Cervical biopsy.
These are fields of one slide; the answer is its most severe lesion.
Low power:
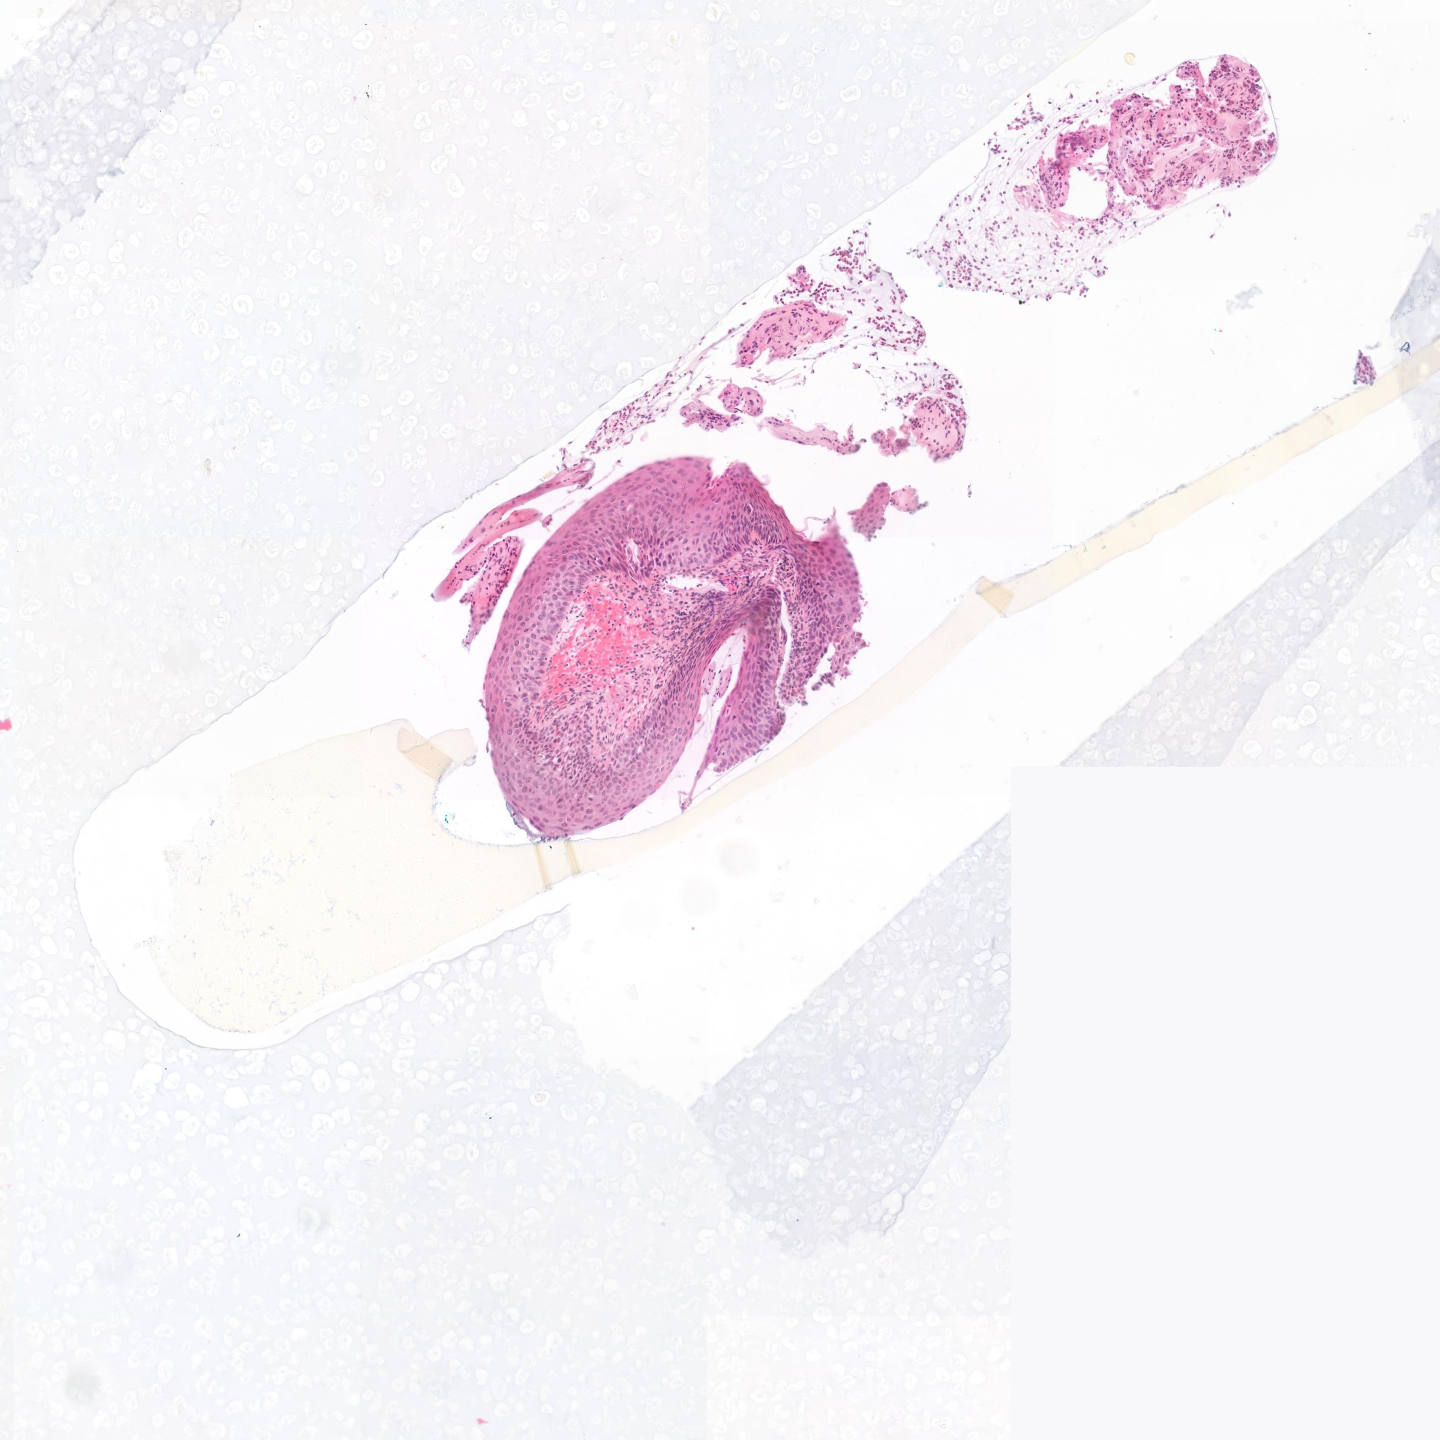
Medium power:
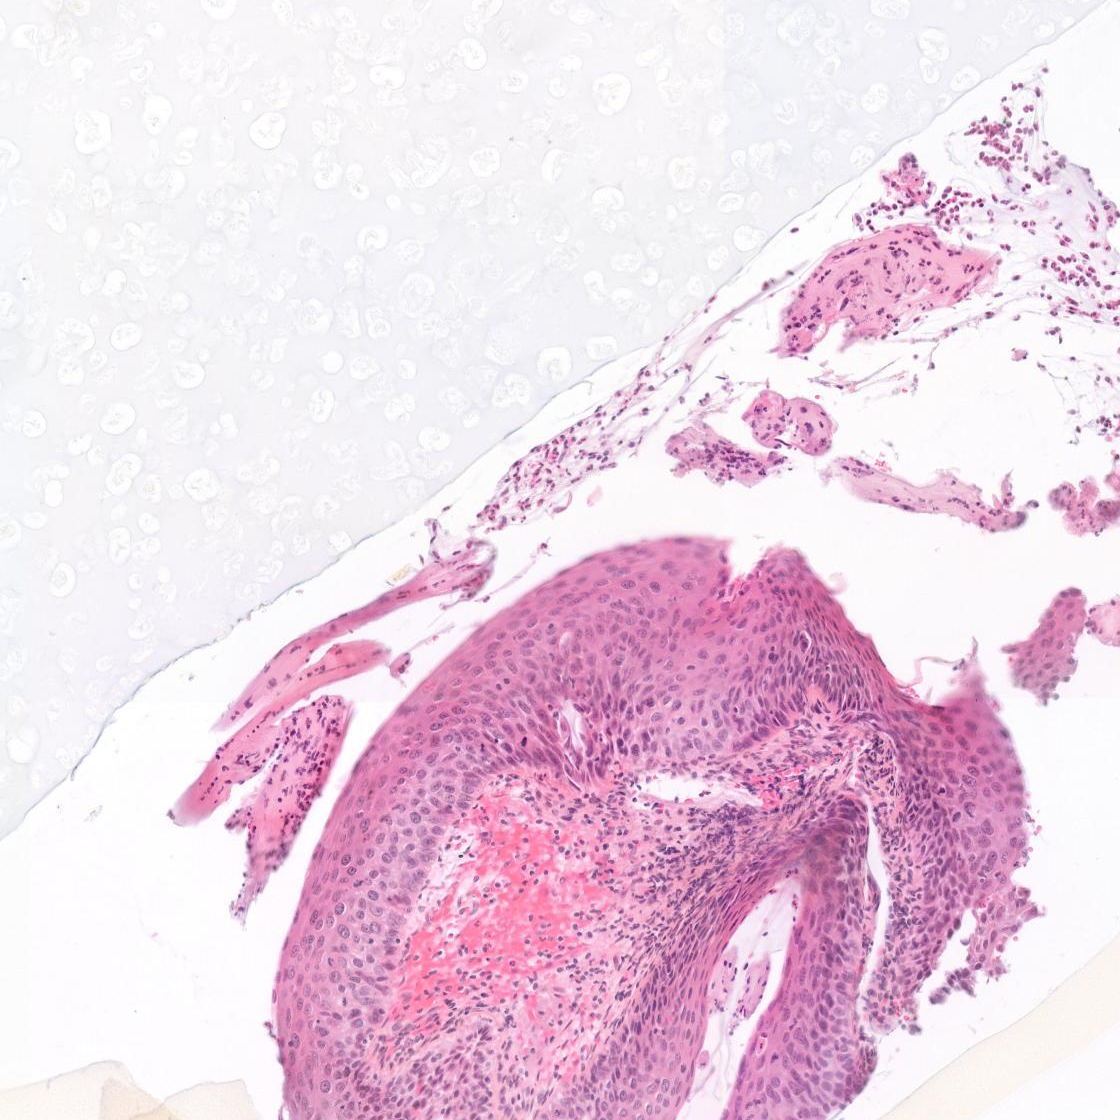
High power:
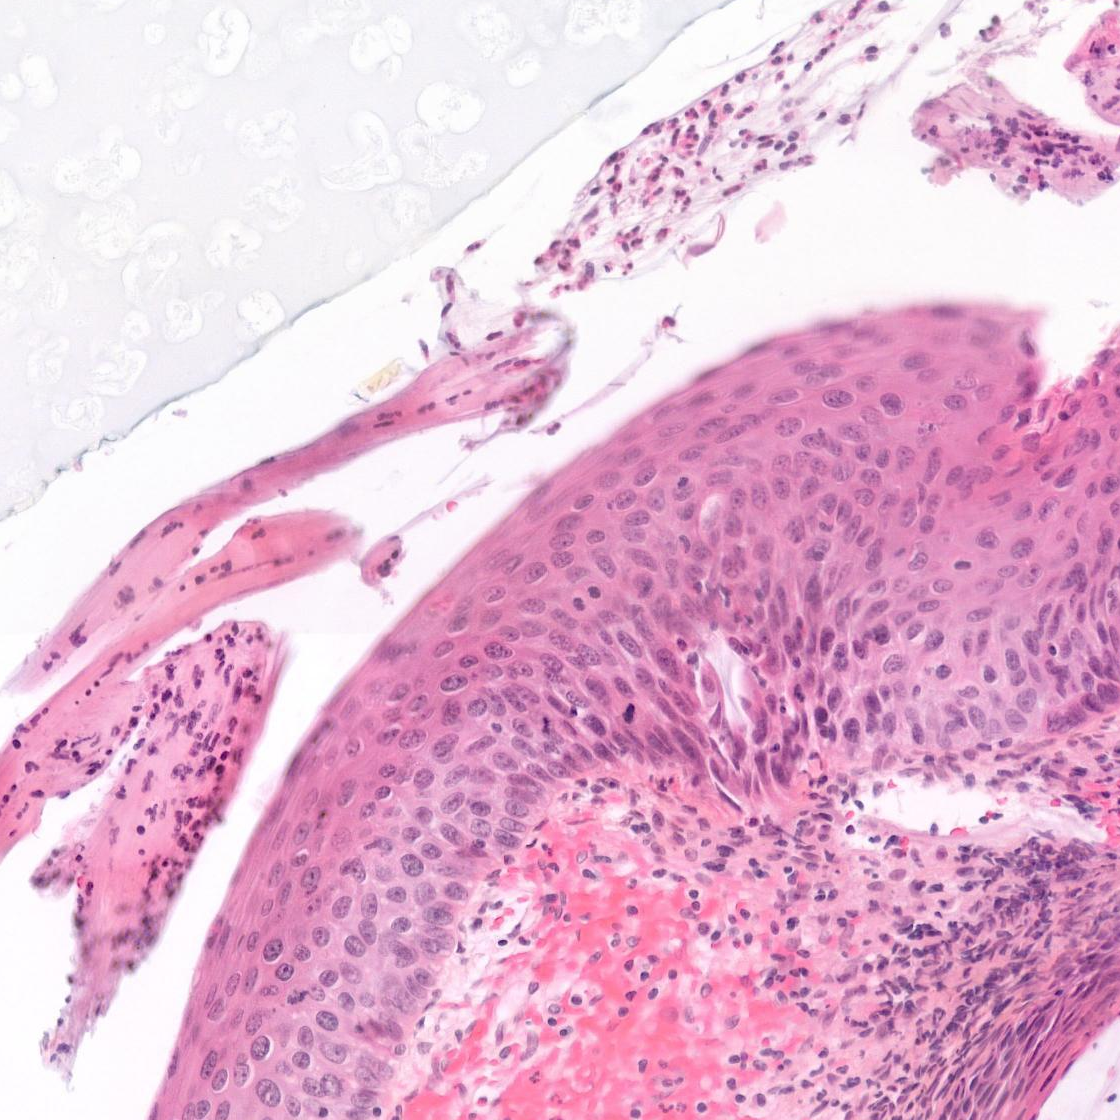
High-grade squamous intraepithelial lesion.